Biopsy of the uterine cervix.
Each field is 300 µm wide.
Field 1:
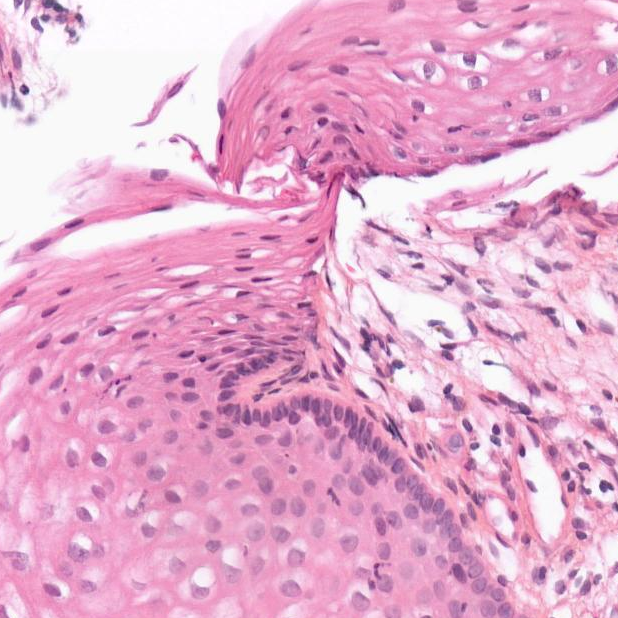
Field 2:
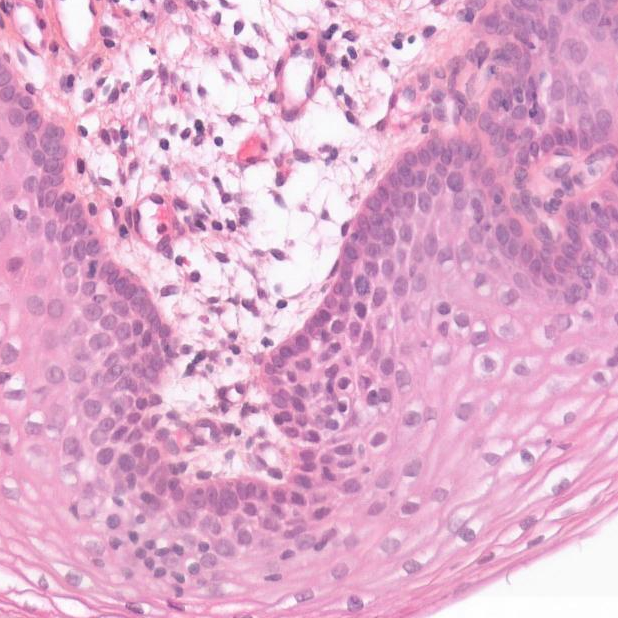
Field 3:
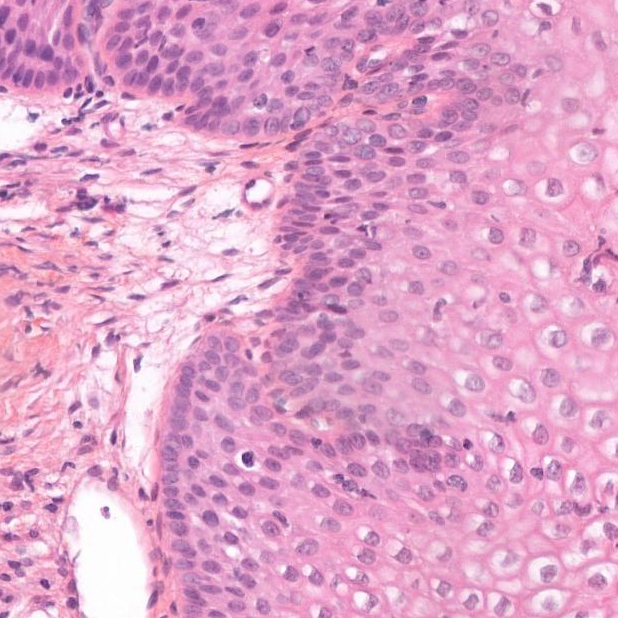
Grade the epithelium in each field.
Field 1: benign (normal or subnormal).
Field 2: benign (normal or subnormal).
Field 3: benign (normal or subnormal).